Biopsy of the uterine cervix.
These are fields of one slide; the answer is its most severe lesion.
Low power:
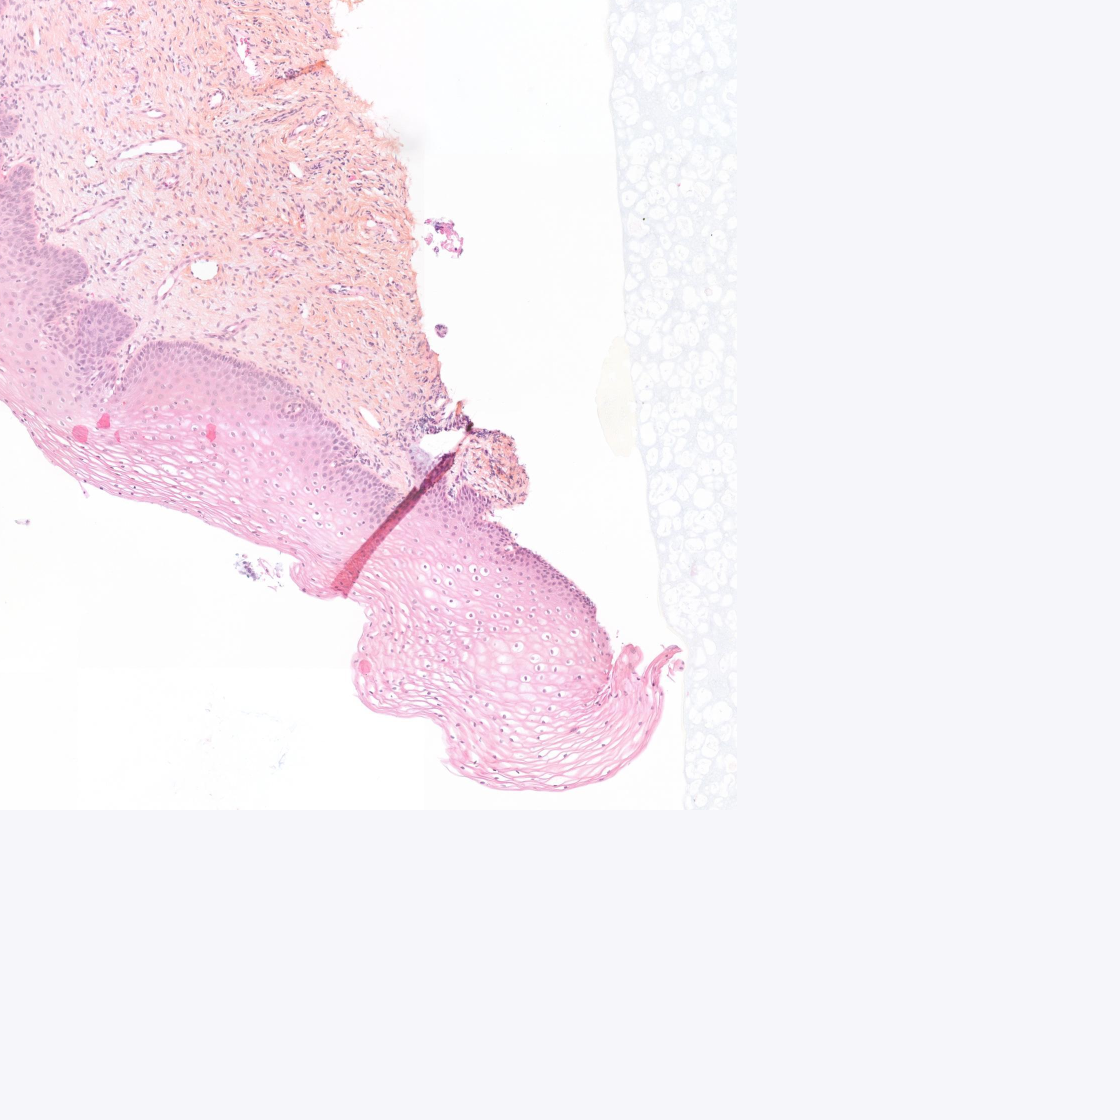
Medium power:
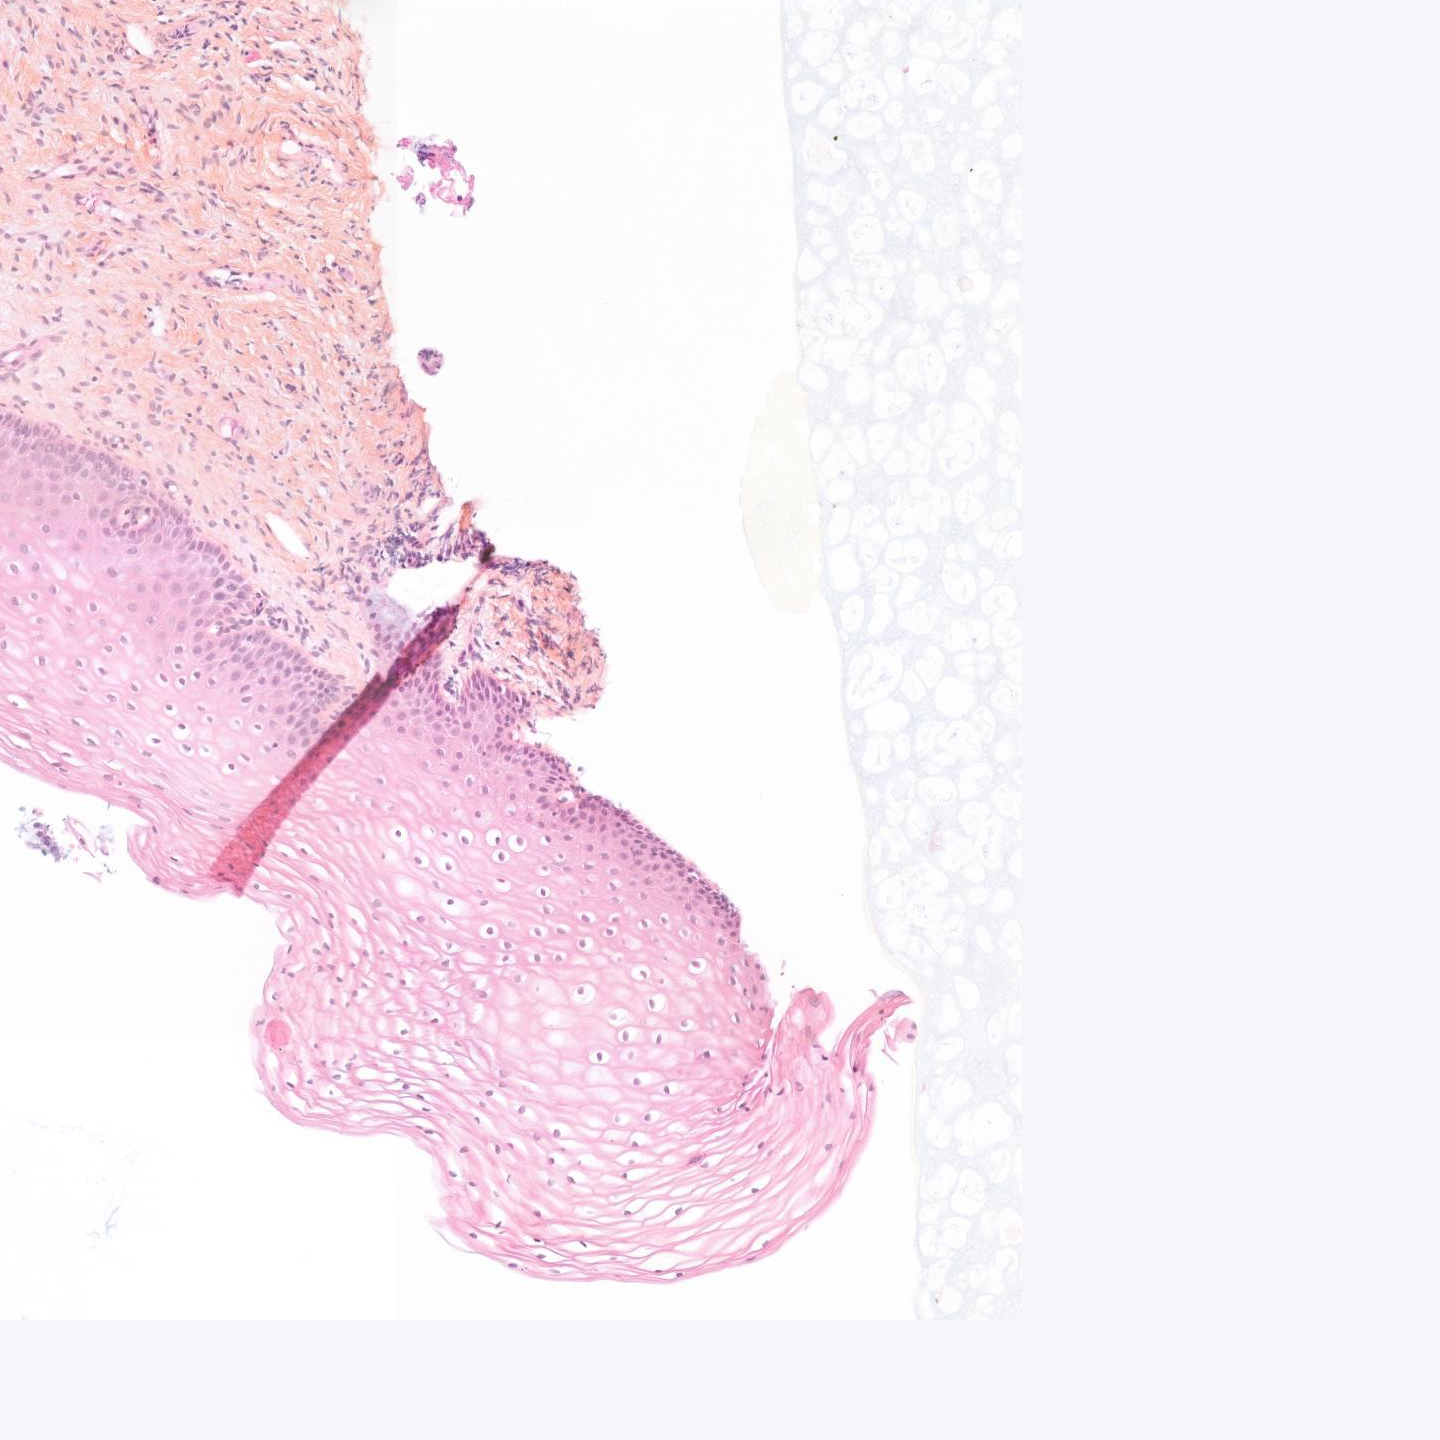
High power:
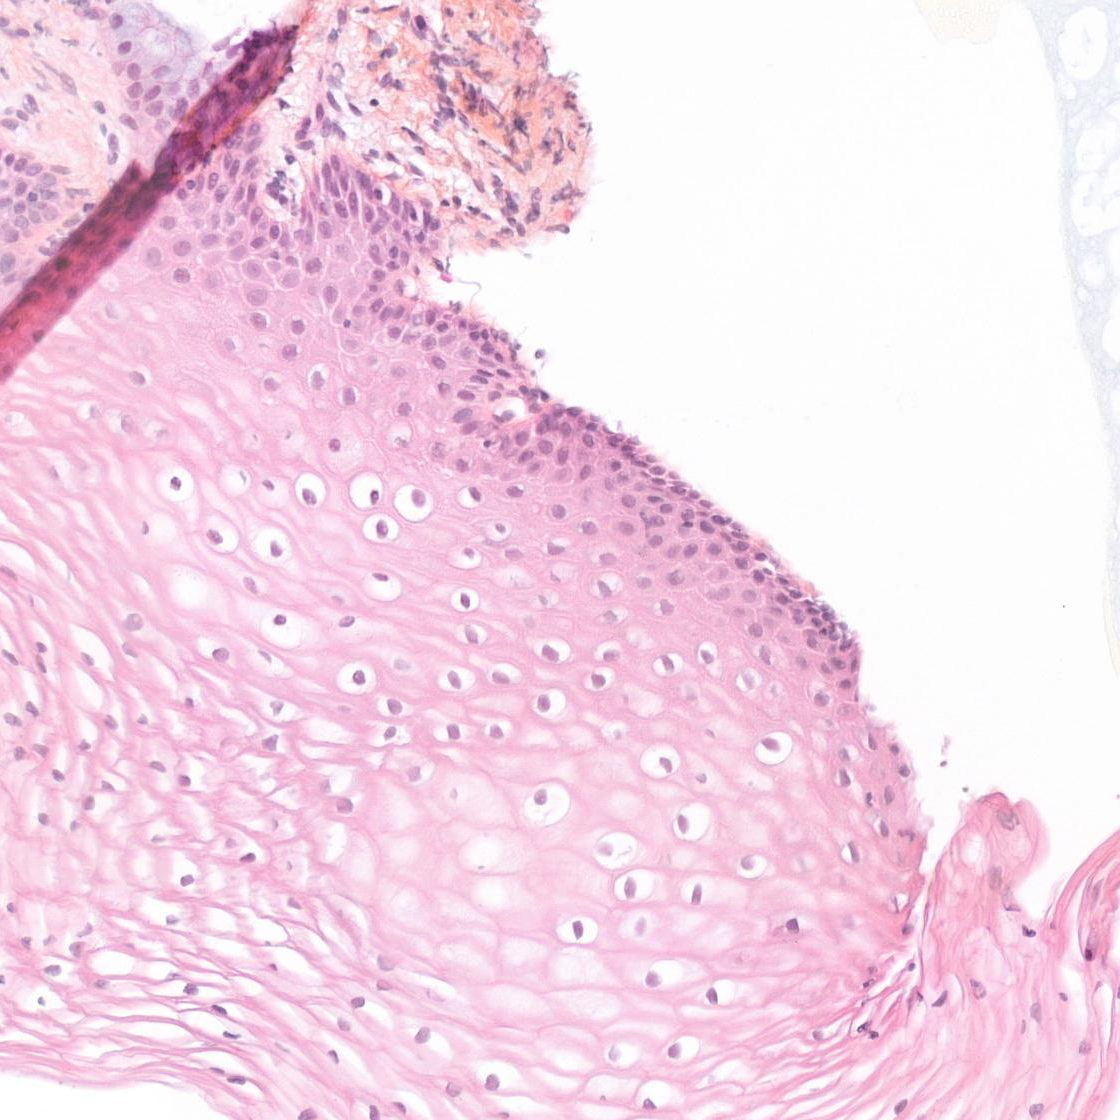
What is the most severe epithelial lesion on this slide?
Slide grade: low-grade squamous intraepithelial lesion.